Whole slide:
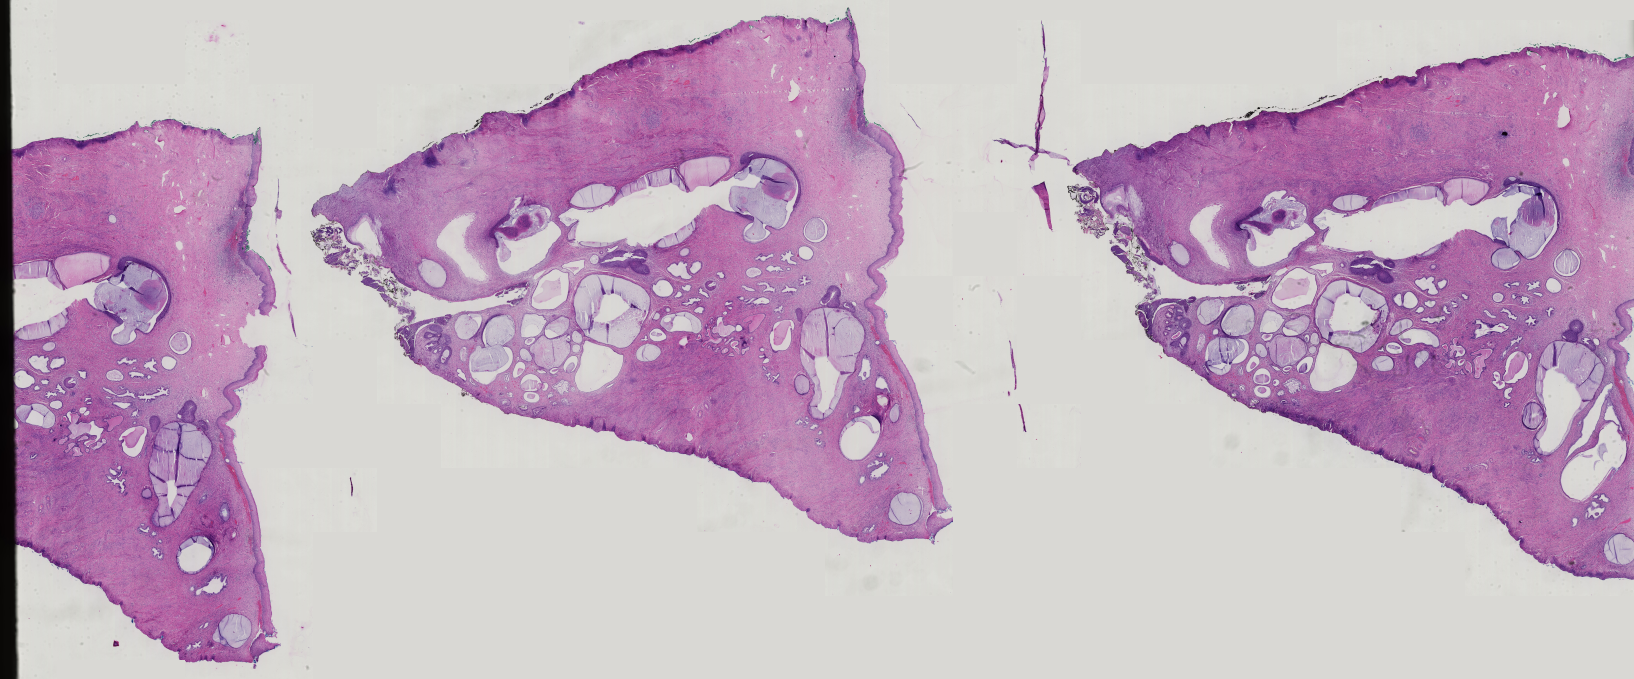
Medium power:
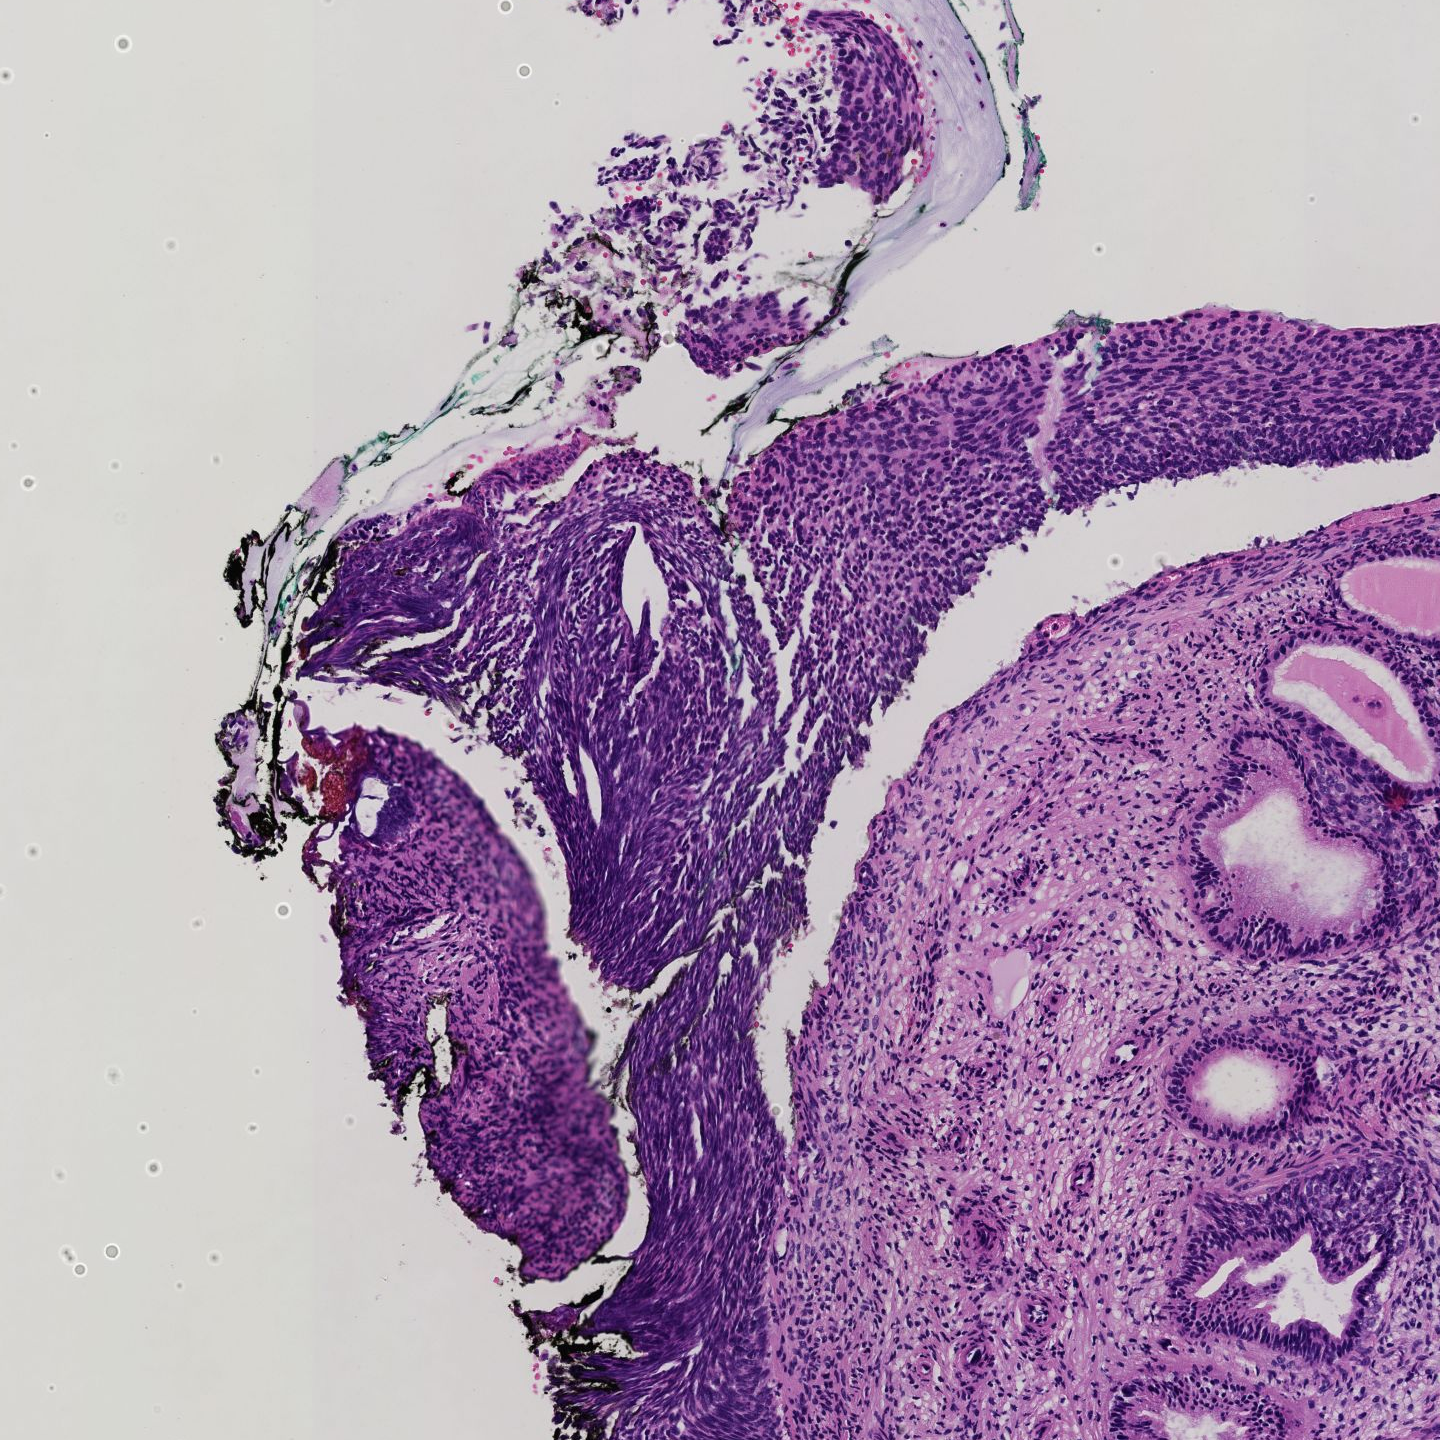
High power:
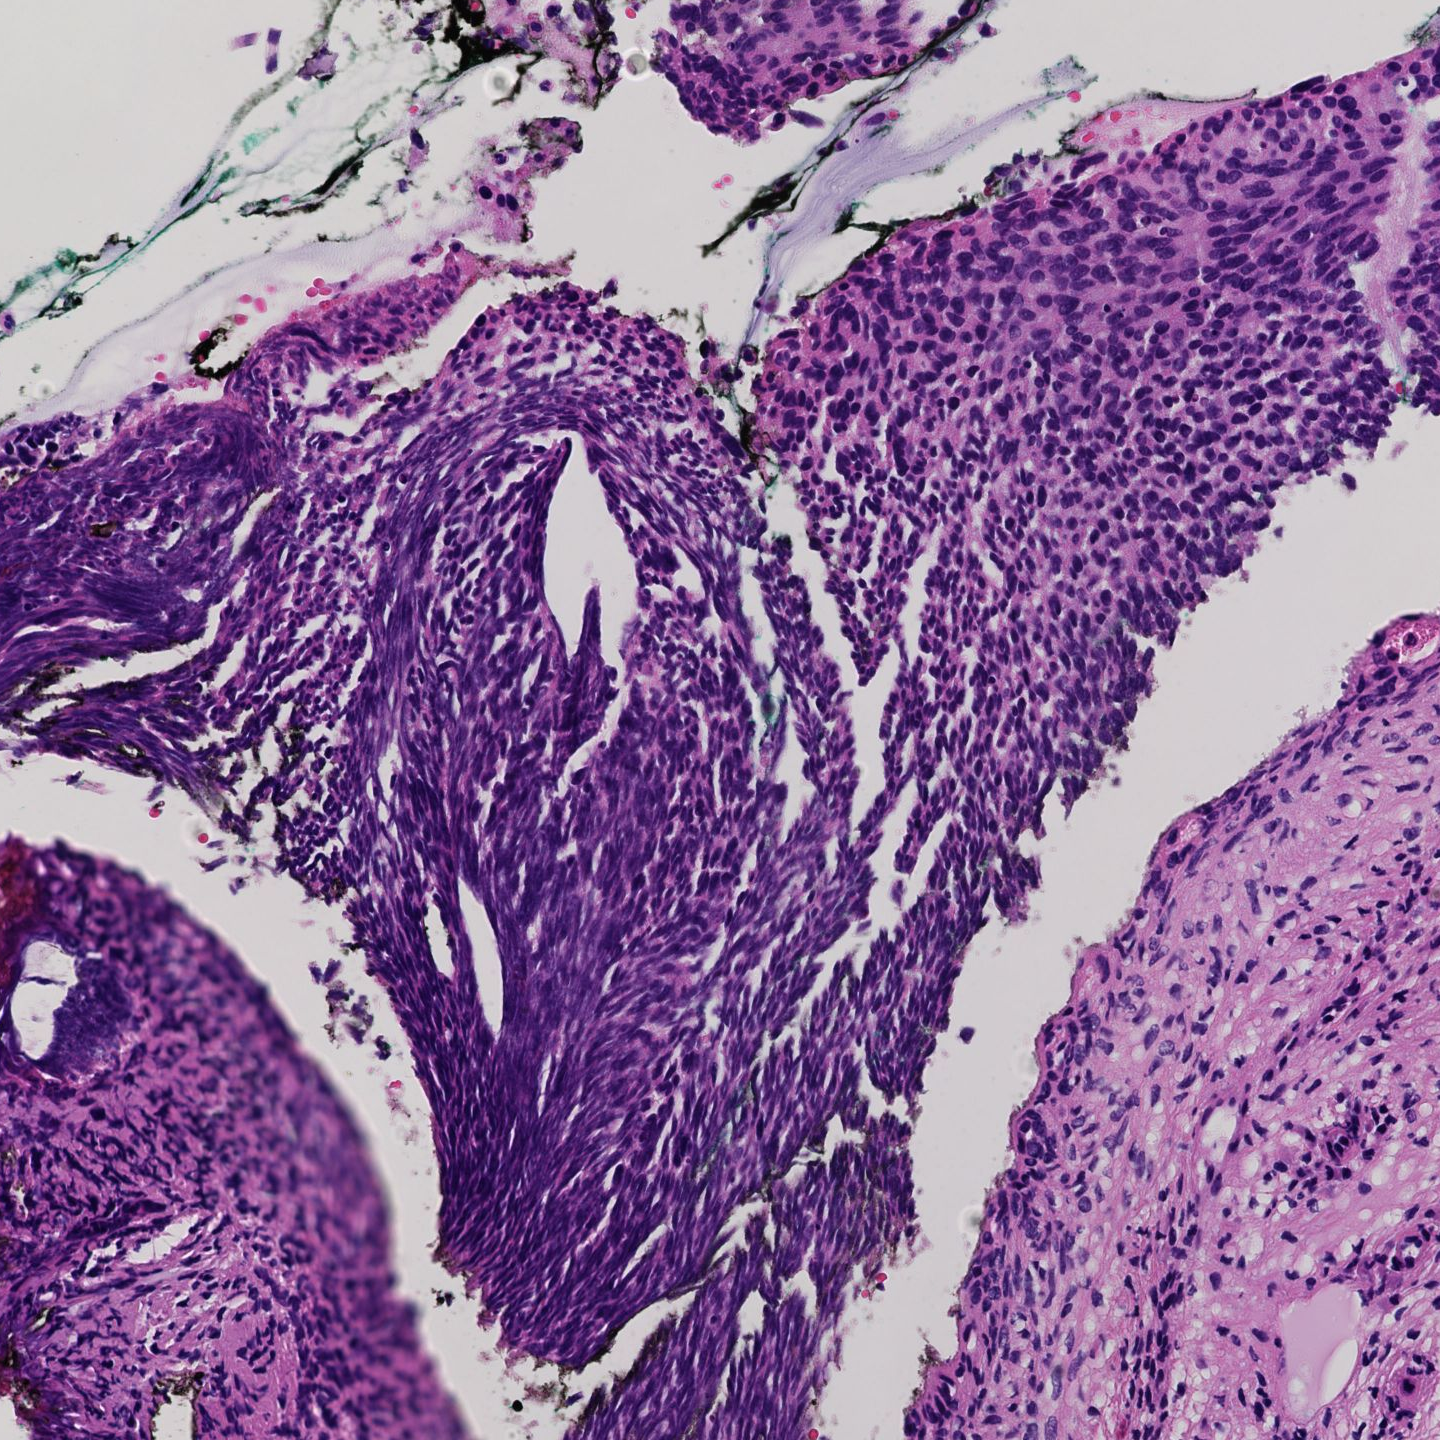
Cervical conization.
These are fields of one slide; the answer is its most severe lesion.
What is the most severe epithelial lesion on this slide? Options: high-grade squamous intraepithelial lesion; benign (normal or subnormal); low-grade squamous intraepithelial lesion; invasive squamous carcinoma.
High-grade squamous intraepithelial lesion.